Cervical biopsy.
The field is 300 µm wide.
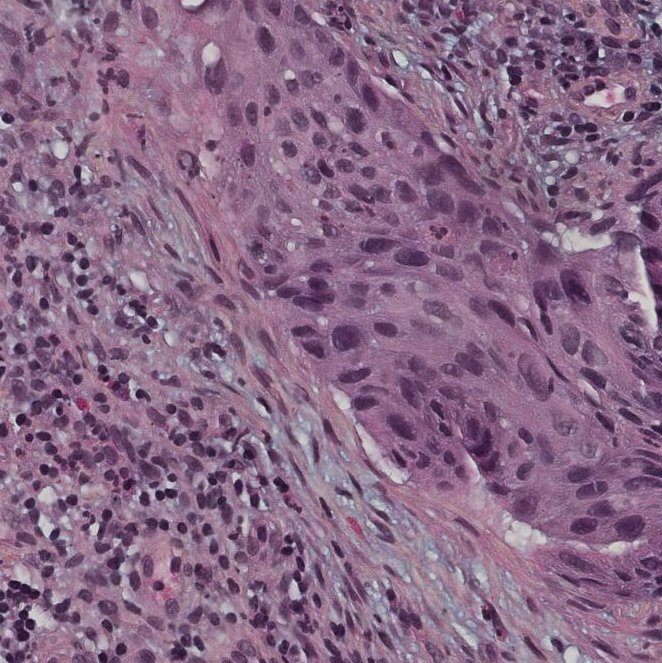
Invasive squamous carcinoma.